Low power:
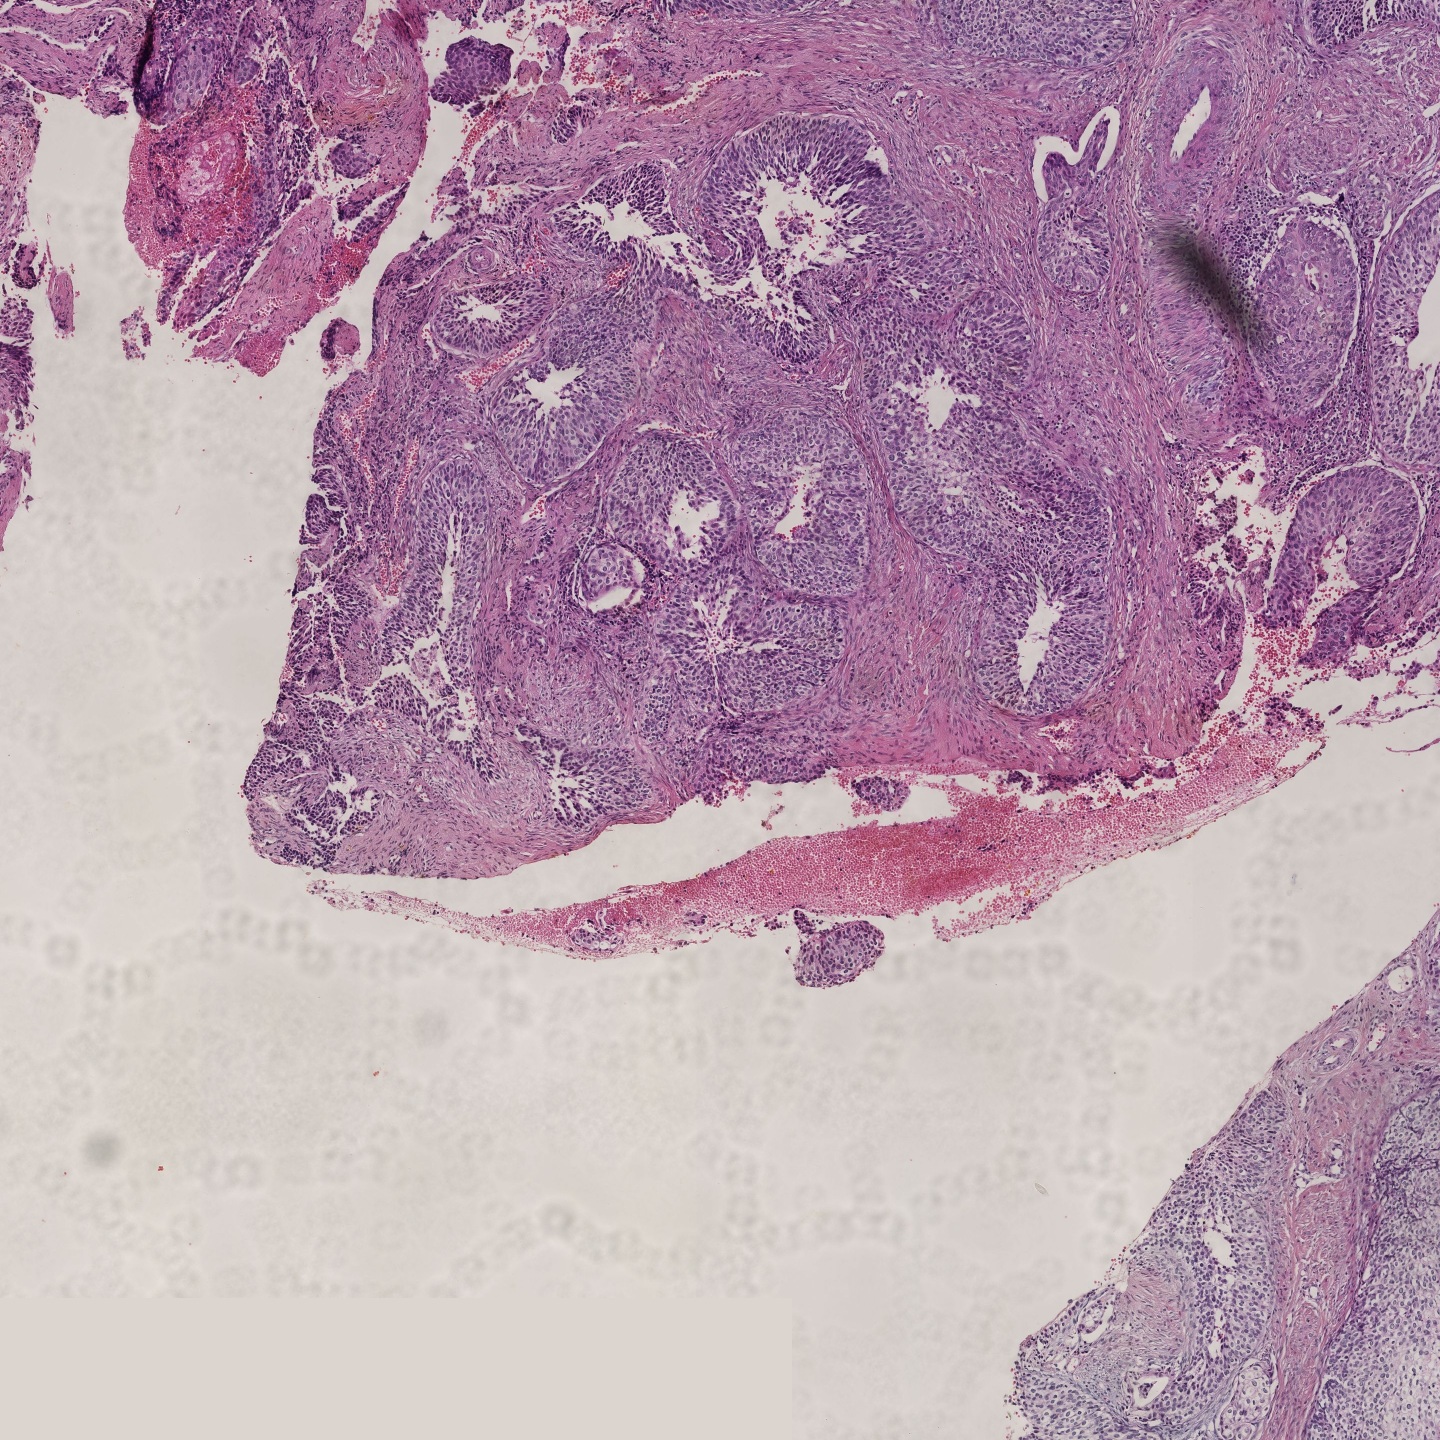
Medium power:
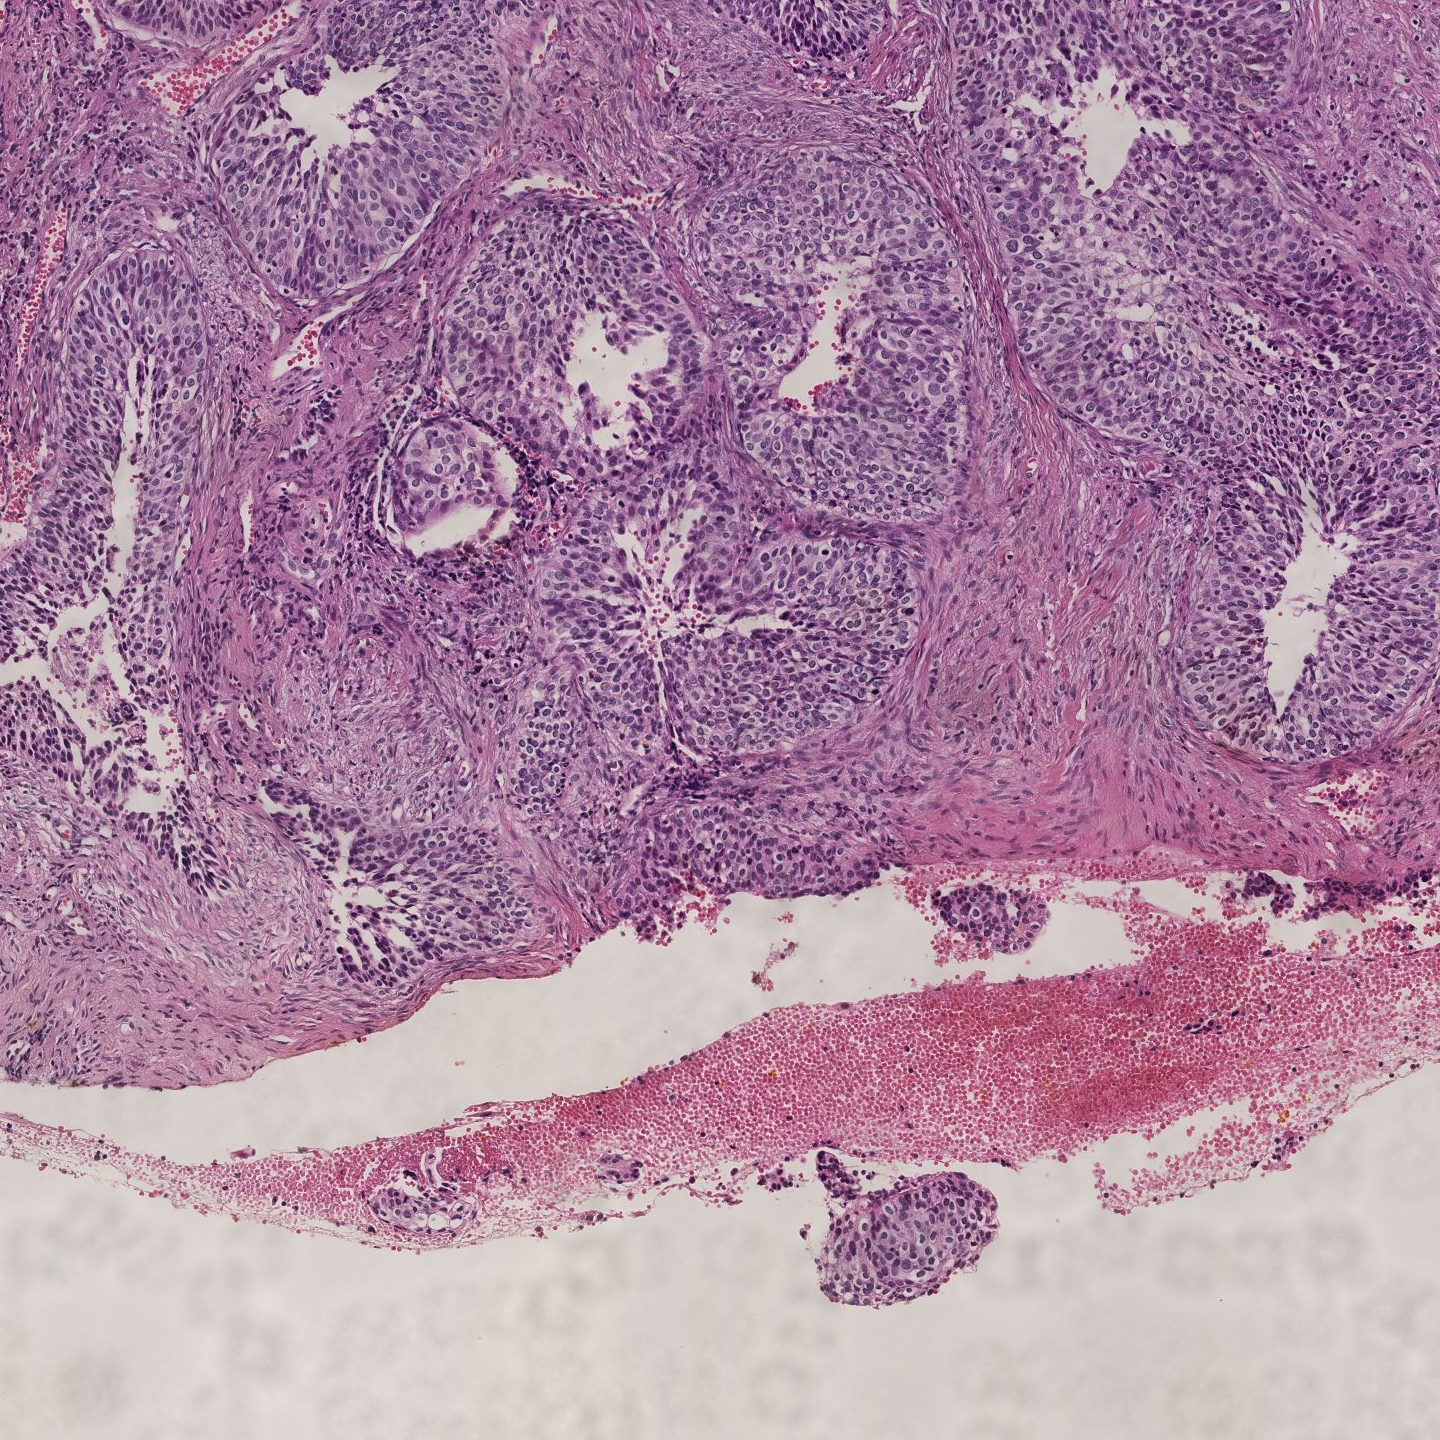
Cone excision of the uterine cervix.
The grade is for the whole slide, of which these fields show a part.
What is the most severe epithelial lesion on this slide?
Most severe finding on the slide: invasive cancer (squamous carcinoma).